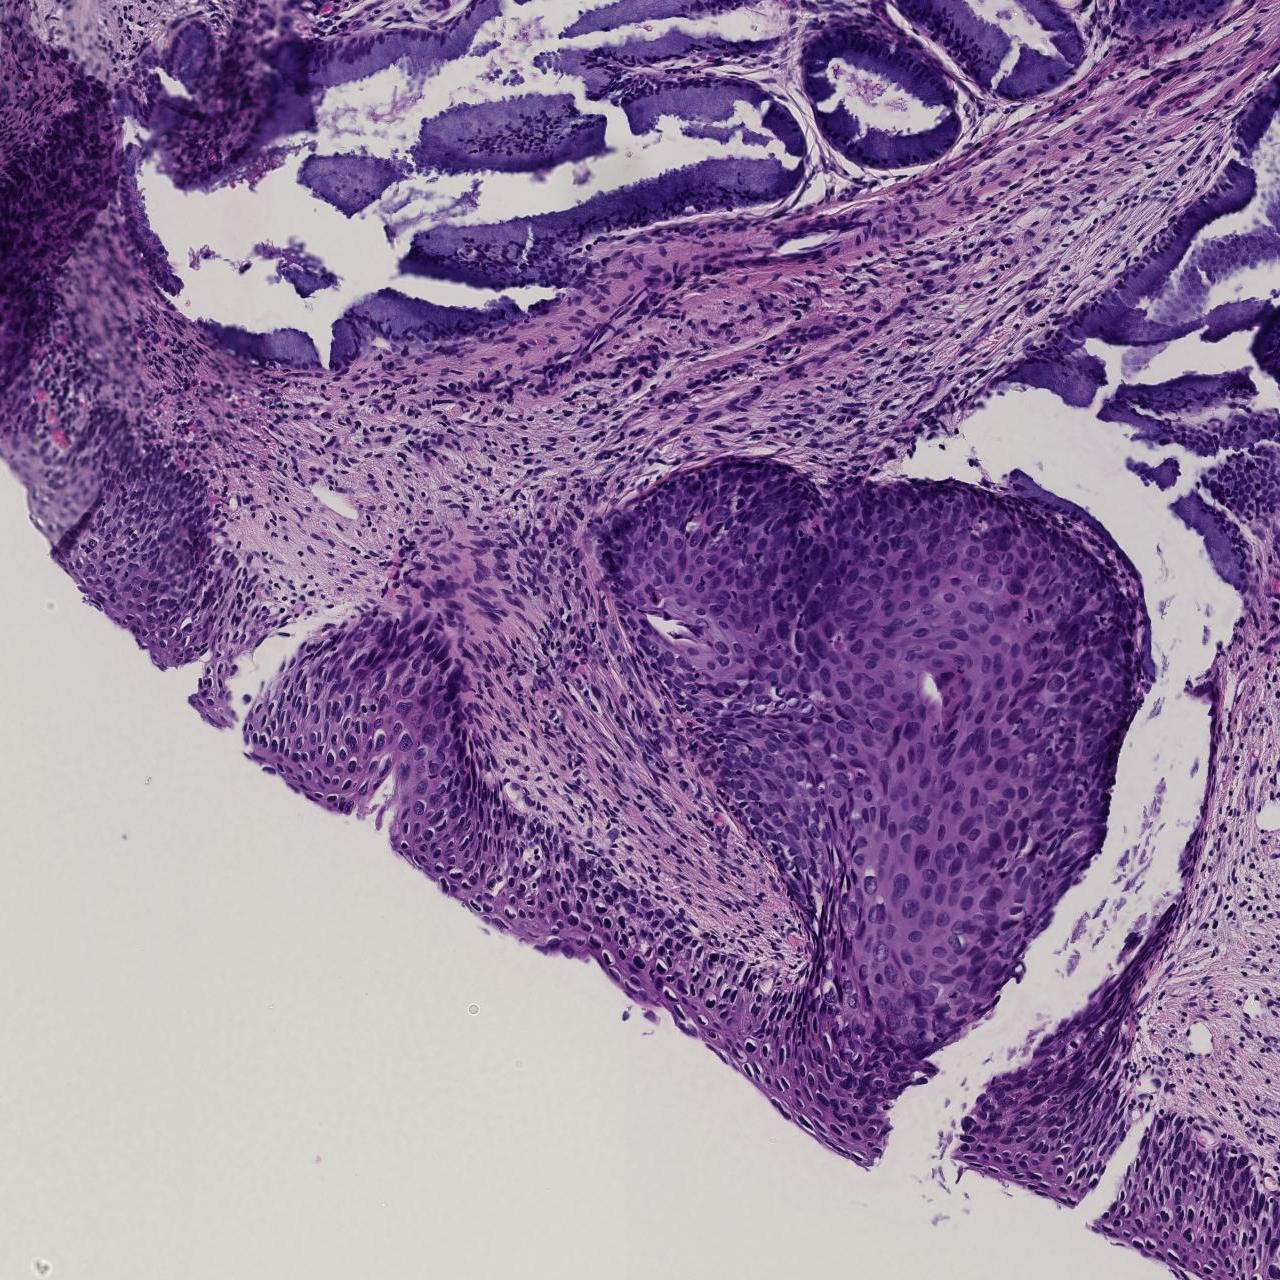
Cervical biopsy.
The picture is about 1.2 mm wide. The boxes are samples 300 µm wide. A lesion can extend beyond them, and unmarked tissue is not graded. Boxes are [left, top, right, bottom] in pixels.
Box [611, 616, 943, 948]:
High-grade squamous intraepithelial lesion.